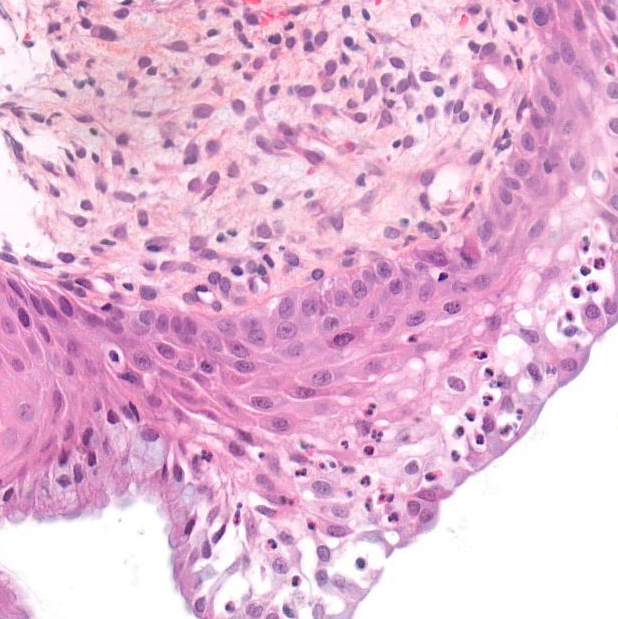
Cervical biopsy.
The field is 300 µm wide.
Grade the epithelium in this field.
Benign (normal or subnormal).